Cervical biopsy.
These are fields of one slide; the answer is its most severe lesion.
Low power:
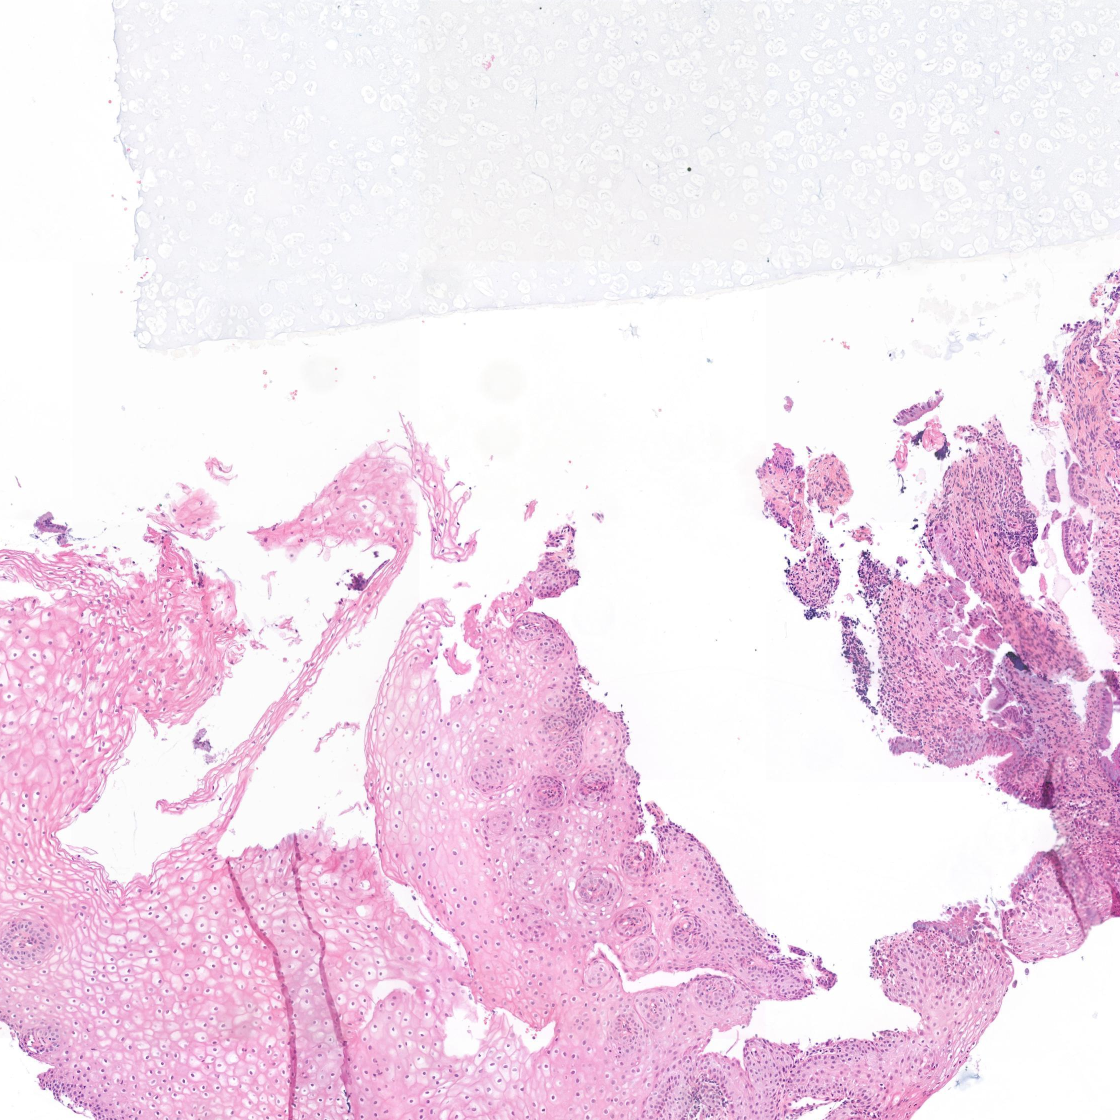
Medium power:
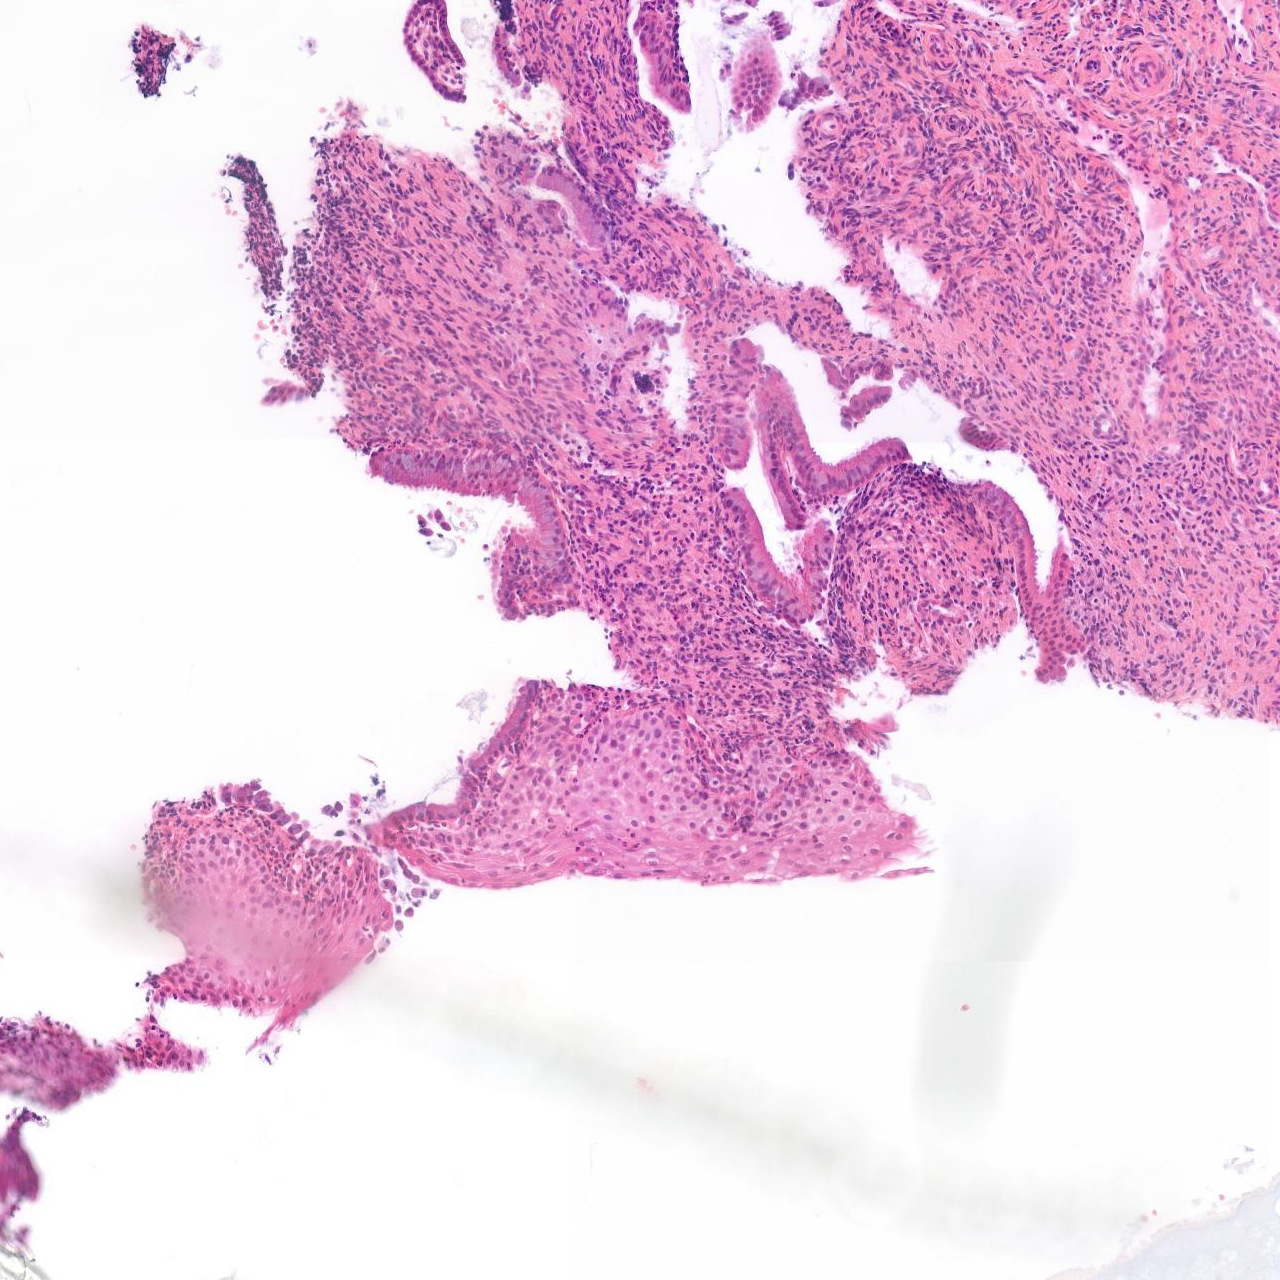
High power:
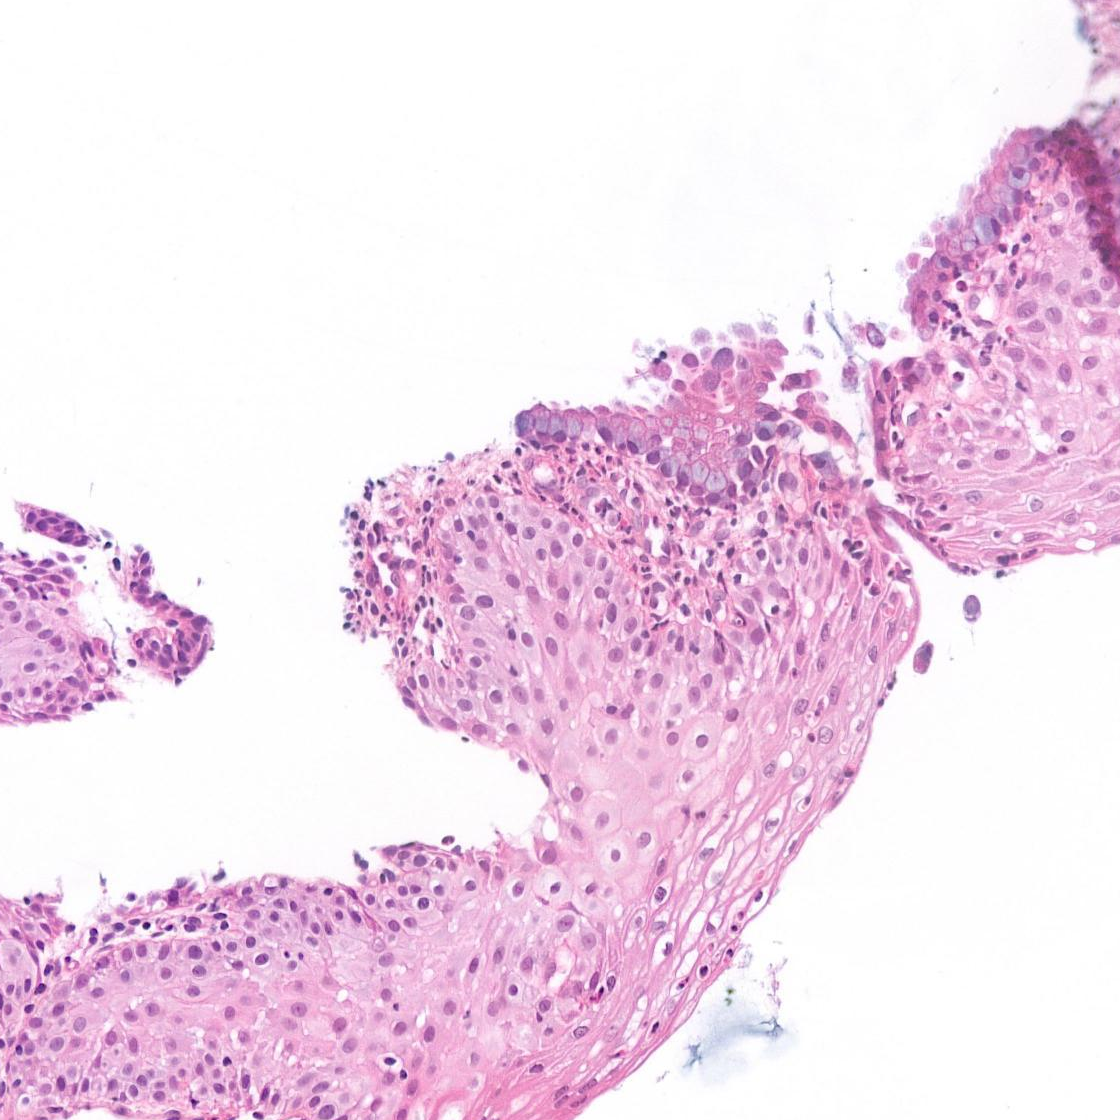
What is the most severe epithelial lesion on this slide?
Slide grade: benign.